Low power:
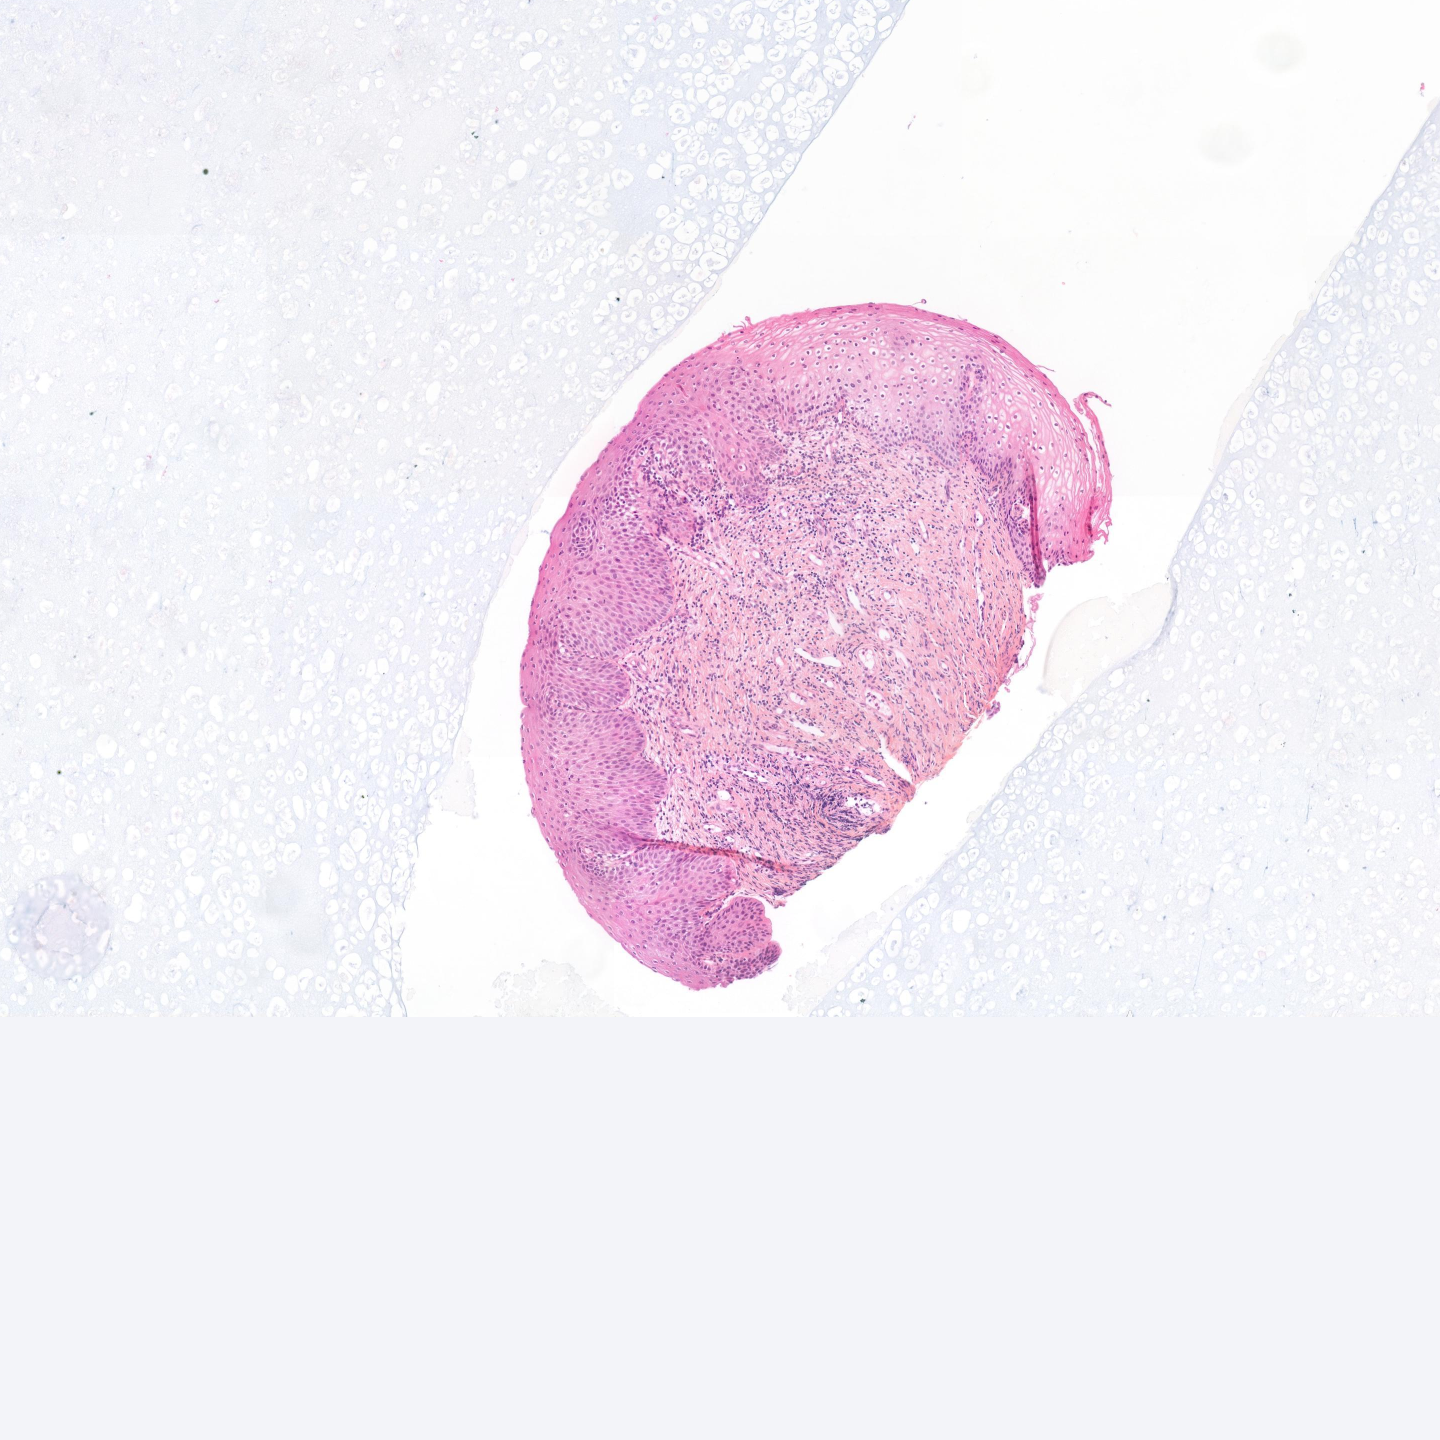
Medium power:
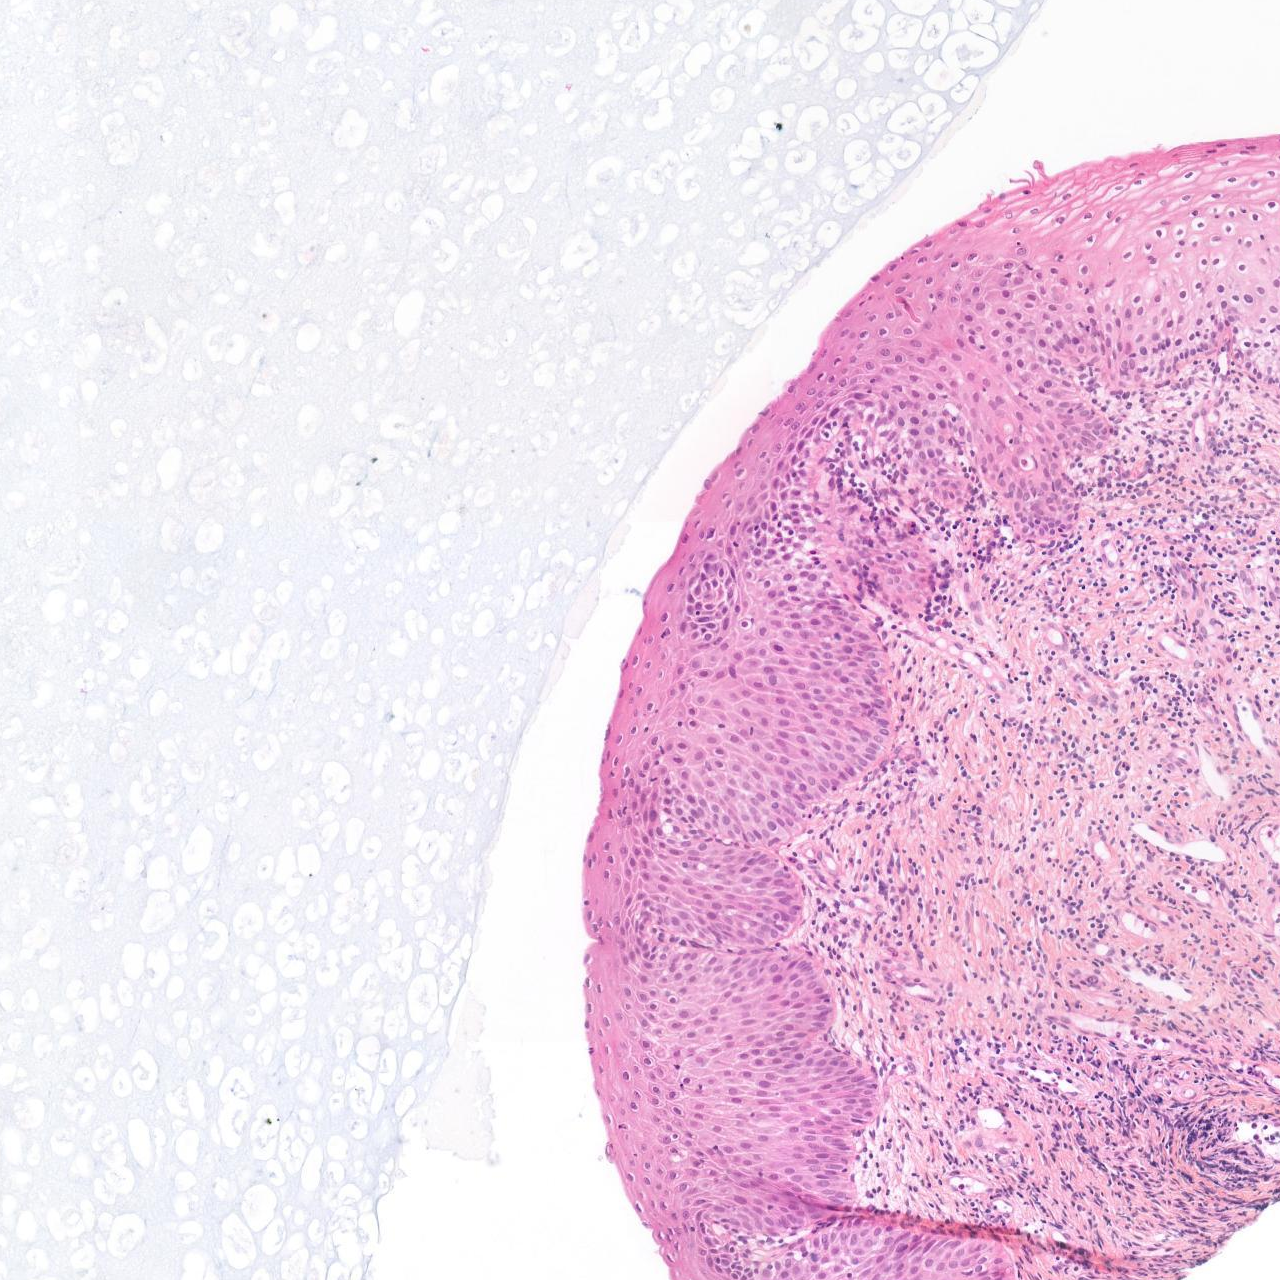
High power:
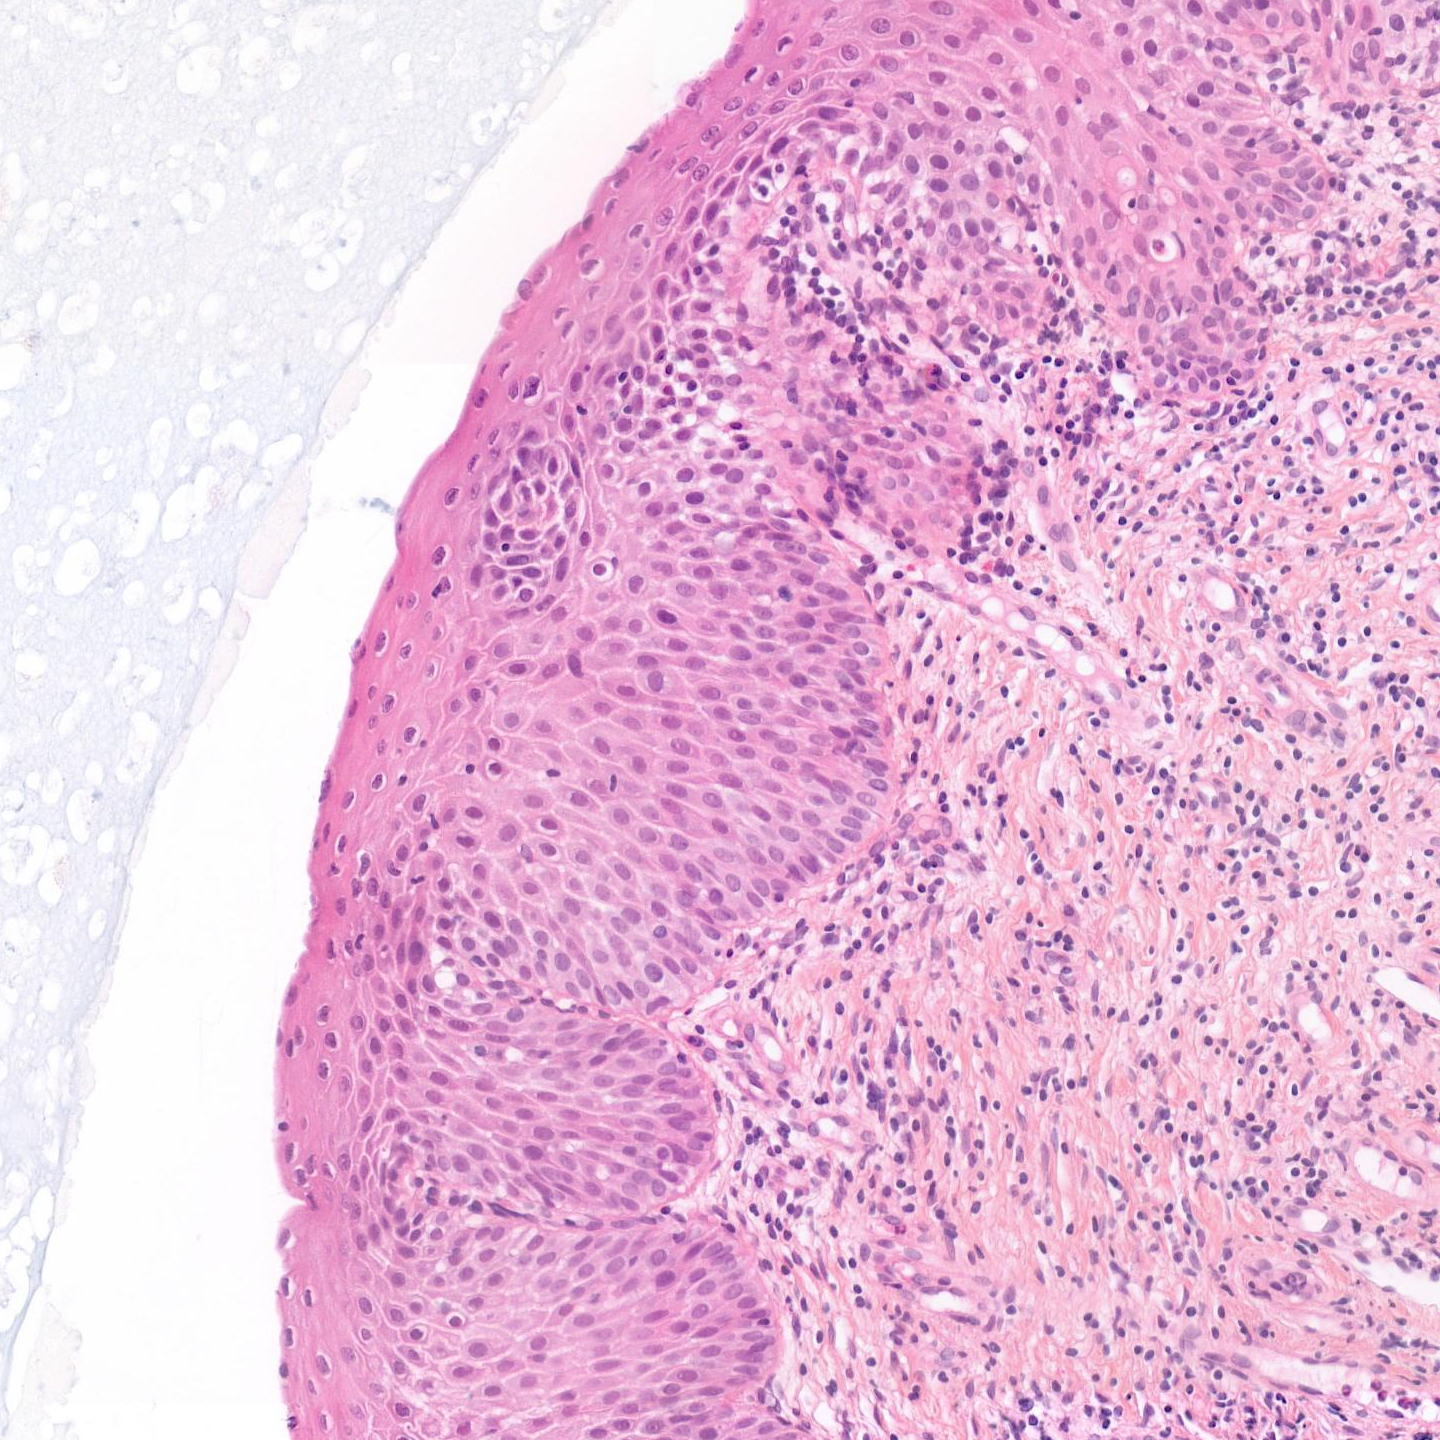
Cervical biopsy.
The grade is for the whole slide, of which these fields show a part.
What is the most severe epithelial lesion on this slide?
Benign.